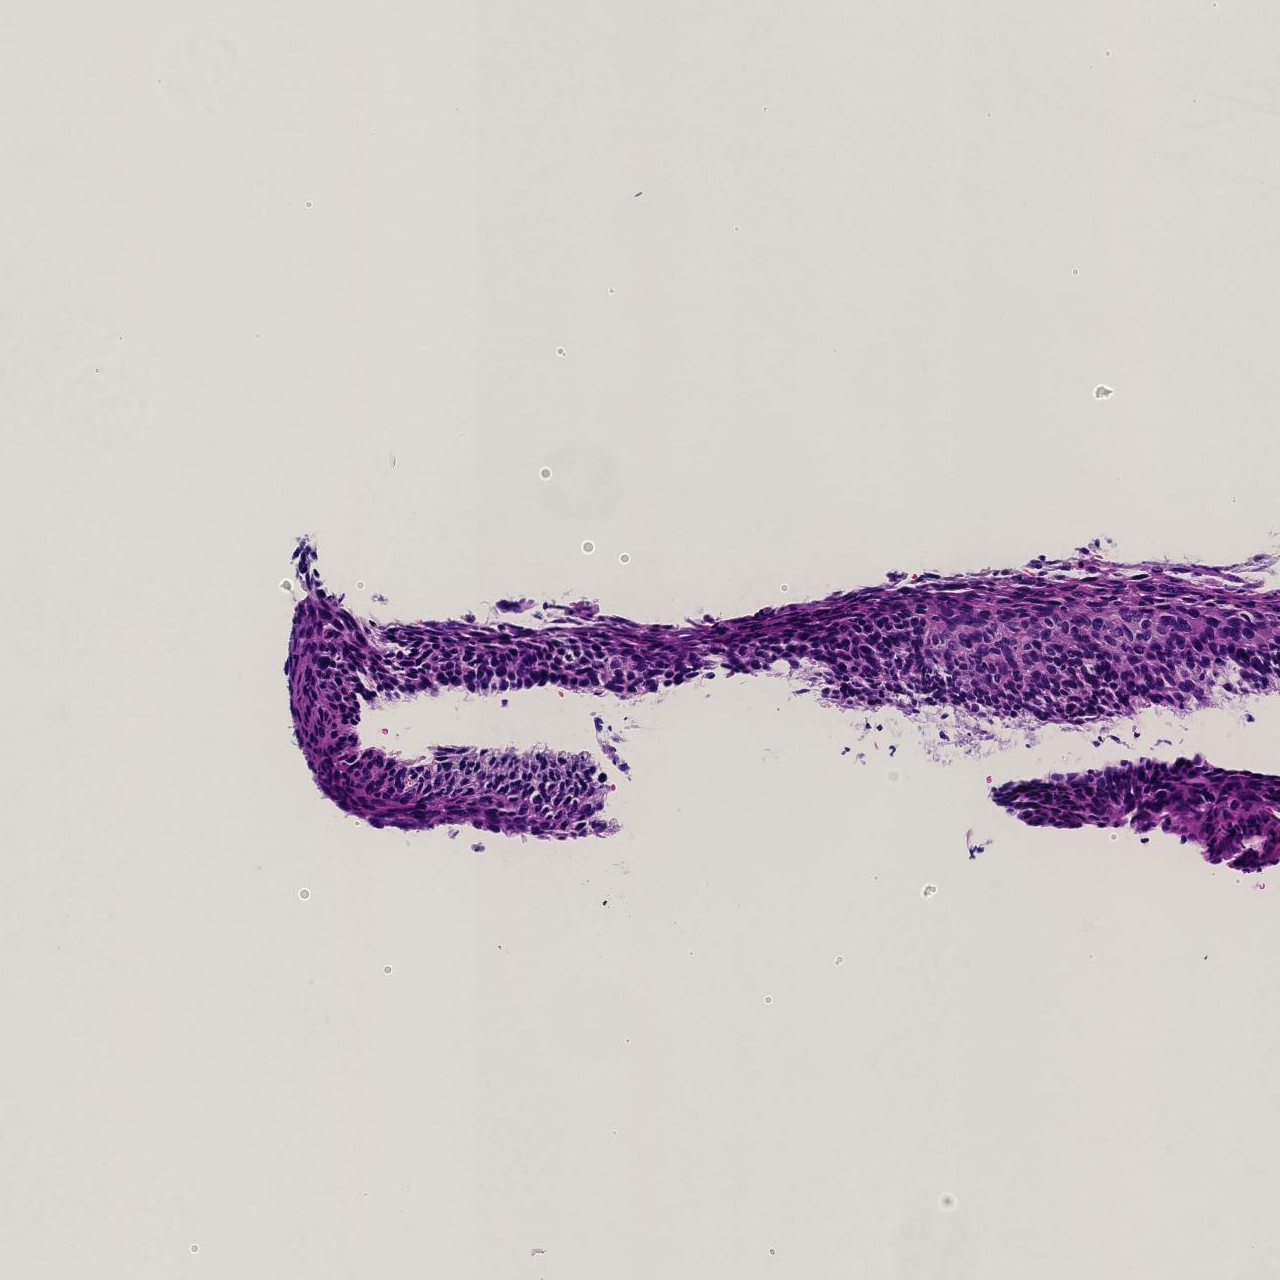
Biopsy of the uterine cervix.
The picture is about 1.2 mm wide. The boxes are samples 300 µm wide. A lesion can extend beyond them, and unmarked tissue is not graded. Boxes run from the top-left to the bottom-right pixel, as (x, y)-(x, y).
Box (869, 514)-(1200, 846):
HSIL (high-grade squamous intraepithelial lesion).
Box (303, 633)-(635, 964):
HSIL (high-grade squamous intraepithelial lesion).